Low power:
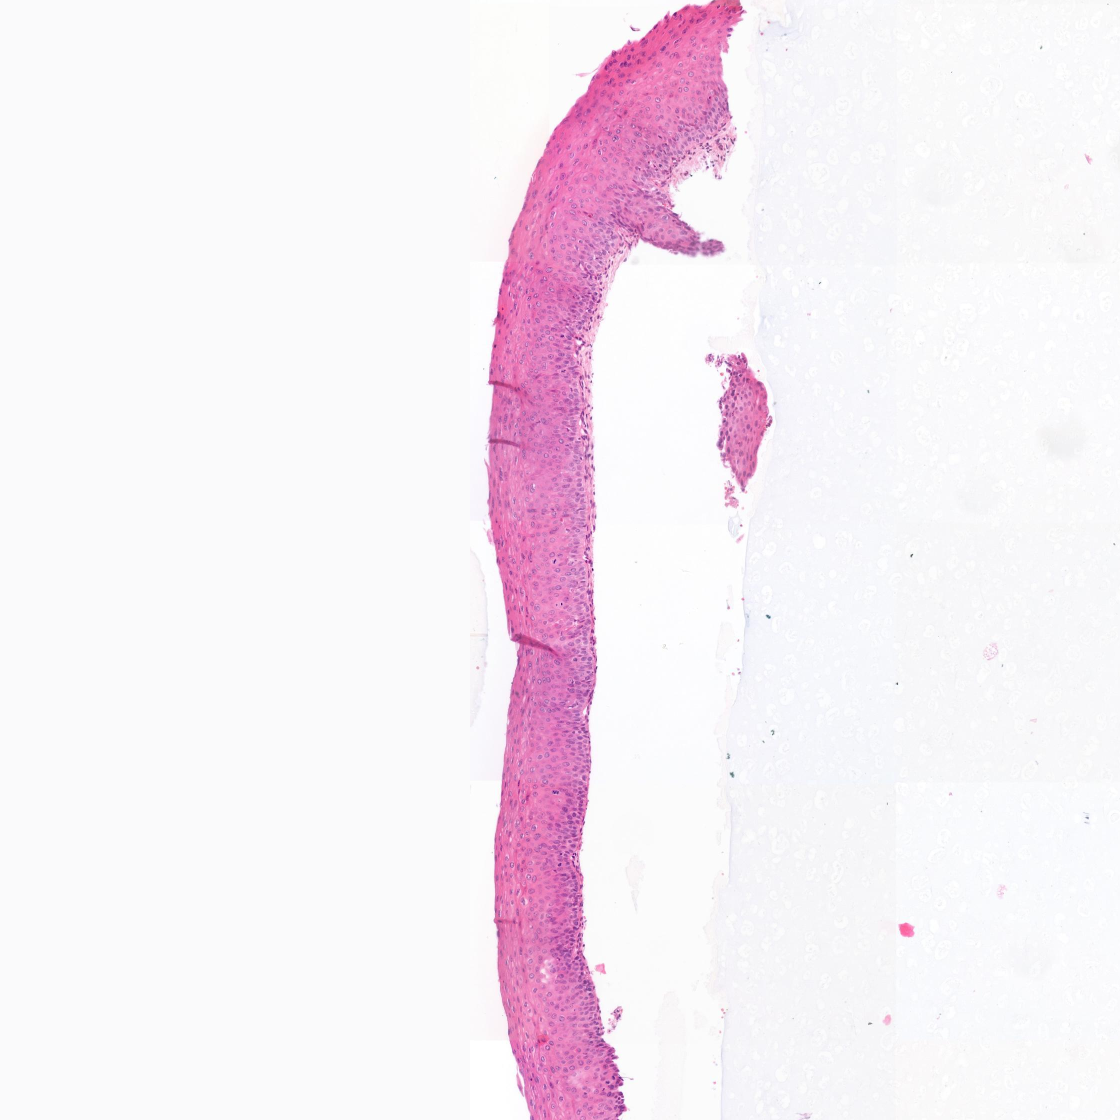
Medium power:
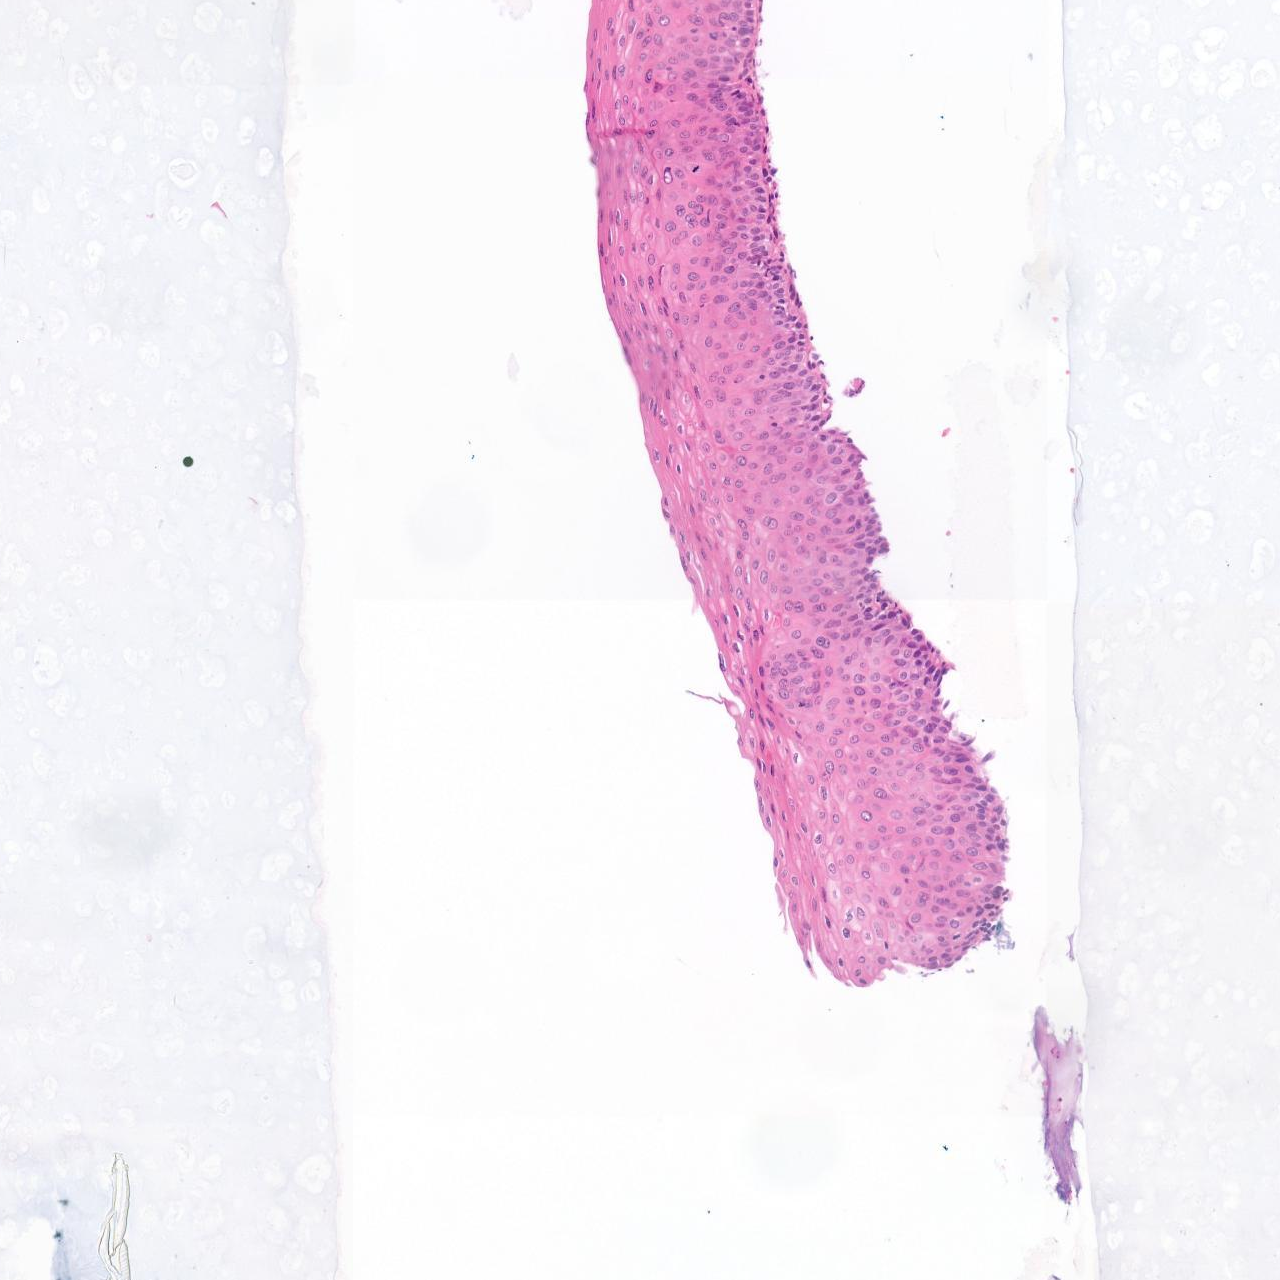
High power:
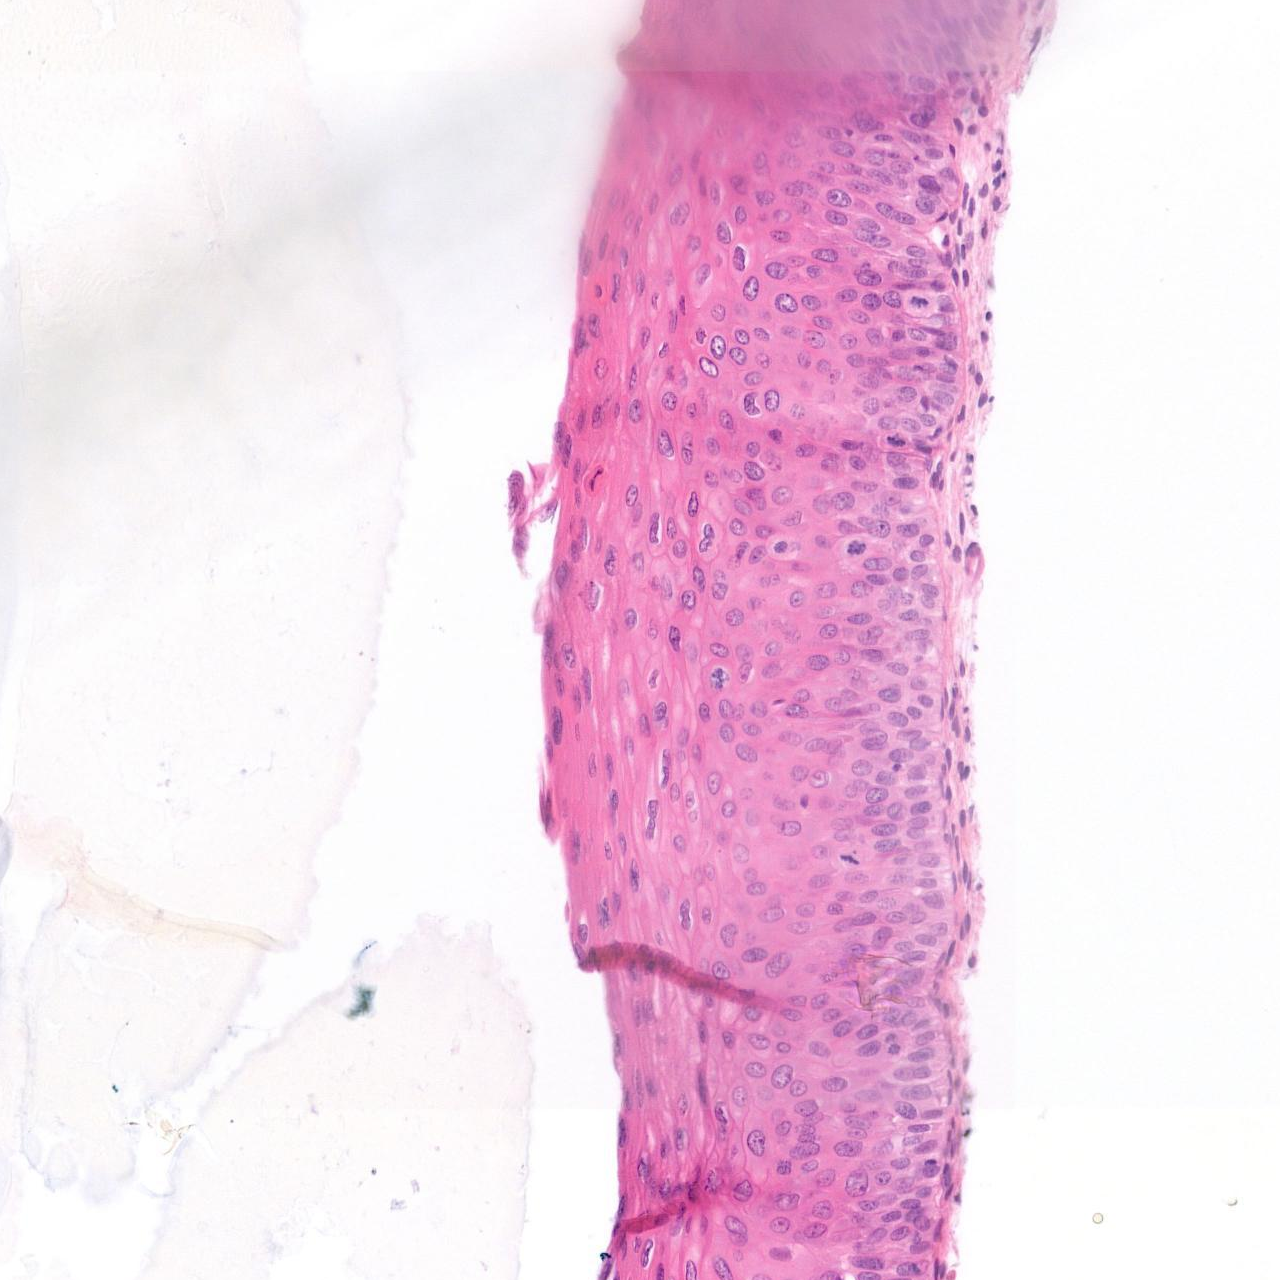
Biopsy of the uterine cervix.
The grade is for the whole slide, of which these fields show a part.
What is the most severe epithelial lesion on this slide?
Slide grade: LSIL (low-grade squamous intraepithelial lesion).